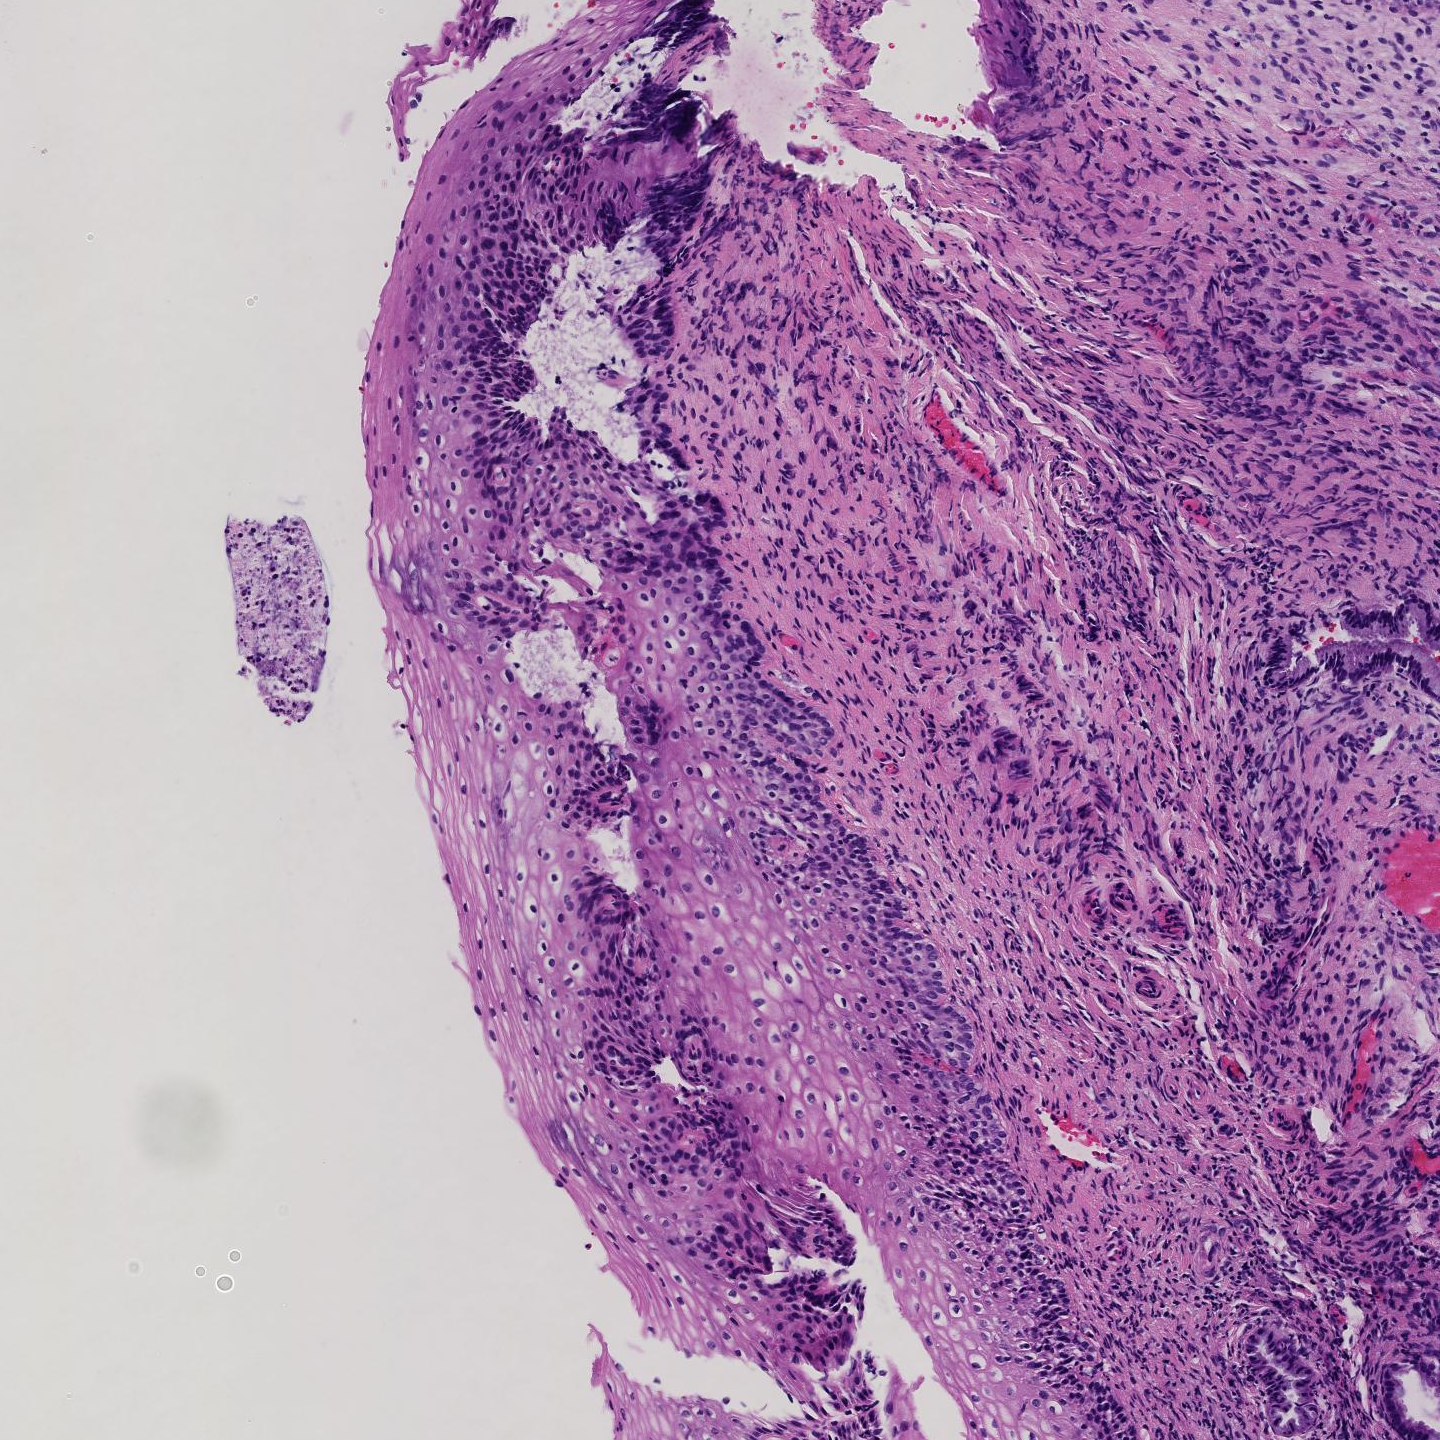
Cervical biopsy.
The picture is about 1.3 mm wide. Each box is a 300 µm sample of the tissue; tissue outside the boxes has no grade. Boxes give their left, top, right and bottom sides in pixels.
Benign (normal or subnormal): left=685, top=683, right=1017, bottom=1014